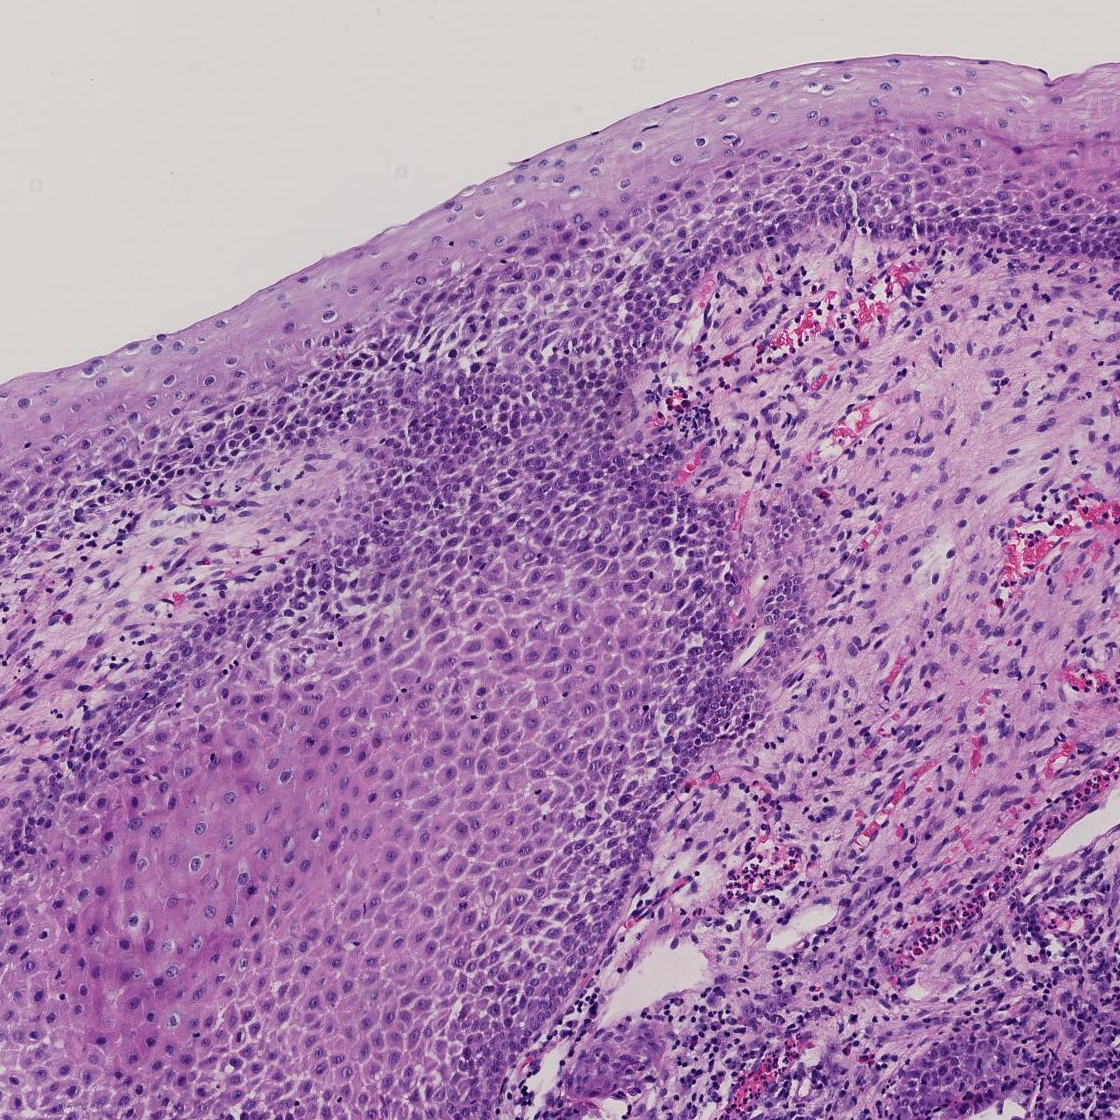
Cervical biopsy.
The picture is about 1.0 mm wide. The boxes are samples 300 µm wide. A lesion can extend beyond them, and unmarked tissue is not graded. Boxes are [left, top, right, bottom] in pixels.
Benign (normal or subnormal): [527, 513, 859, 844]